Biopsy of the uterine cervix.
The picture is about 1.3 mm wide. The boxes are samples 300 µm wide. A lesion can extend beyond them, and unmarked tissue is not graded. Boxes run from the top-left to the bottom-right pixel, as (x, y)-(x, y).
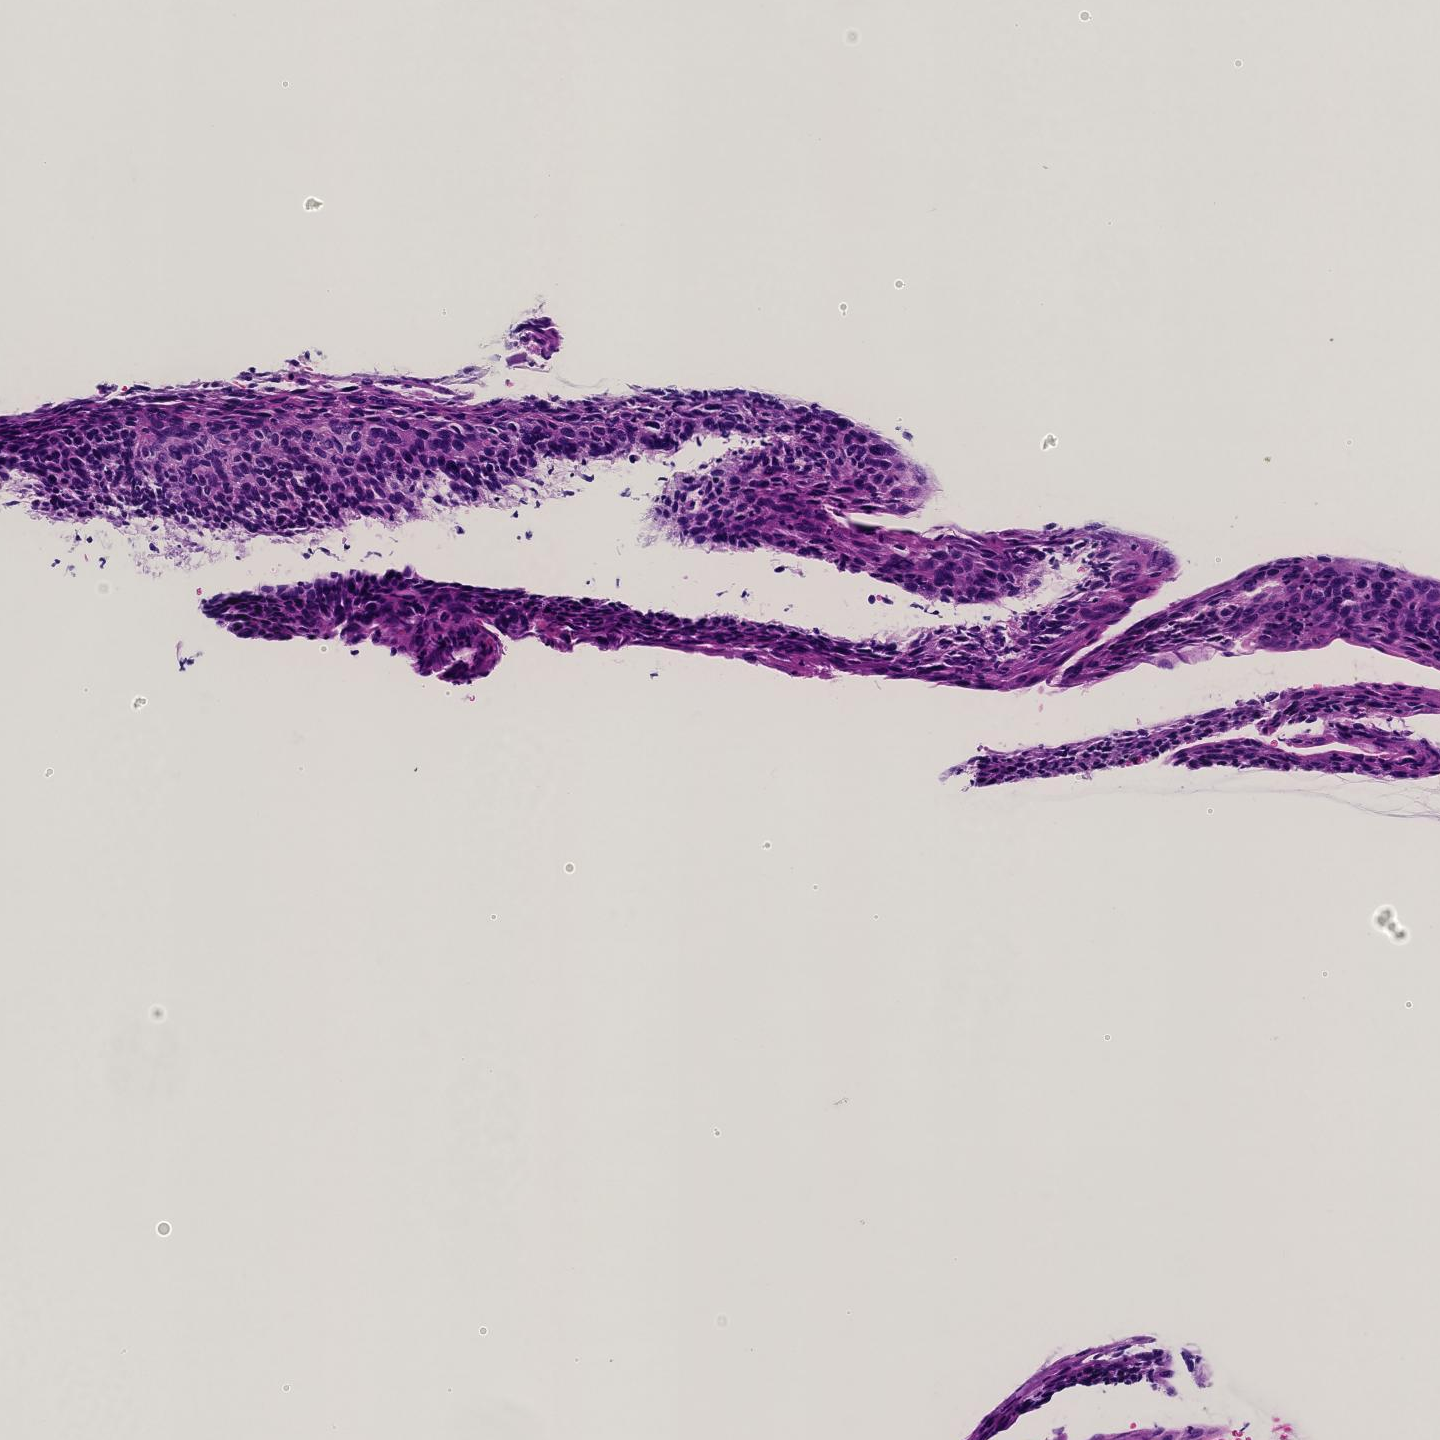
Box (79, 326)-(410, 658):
High-grade squamous intraepithelial lesion.
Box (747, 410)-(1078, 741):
Low-grade squamous intraepithelial lesion.